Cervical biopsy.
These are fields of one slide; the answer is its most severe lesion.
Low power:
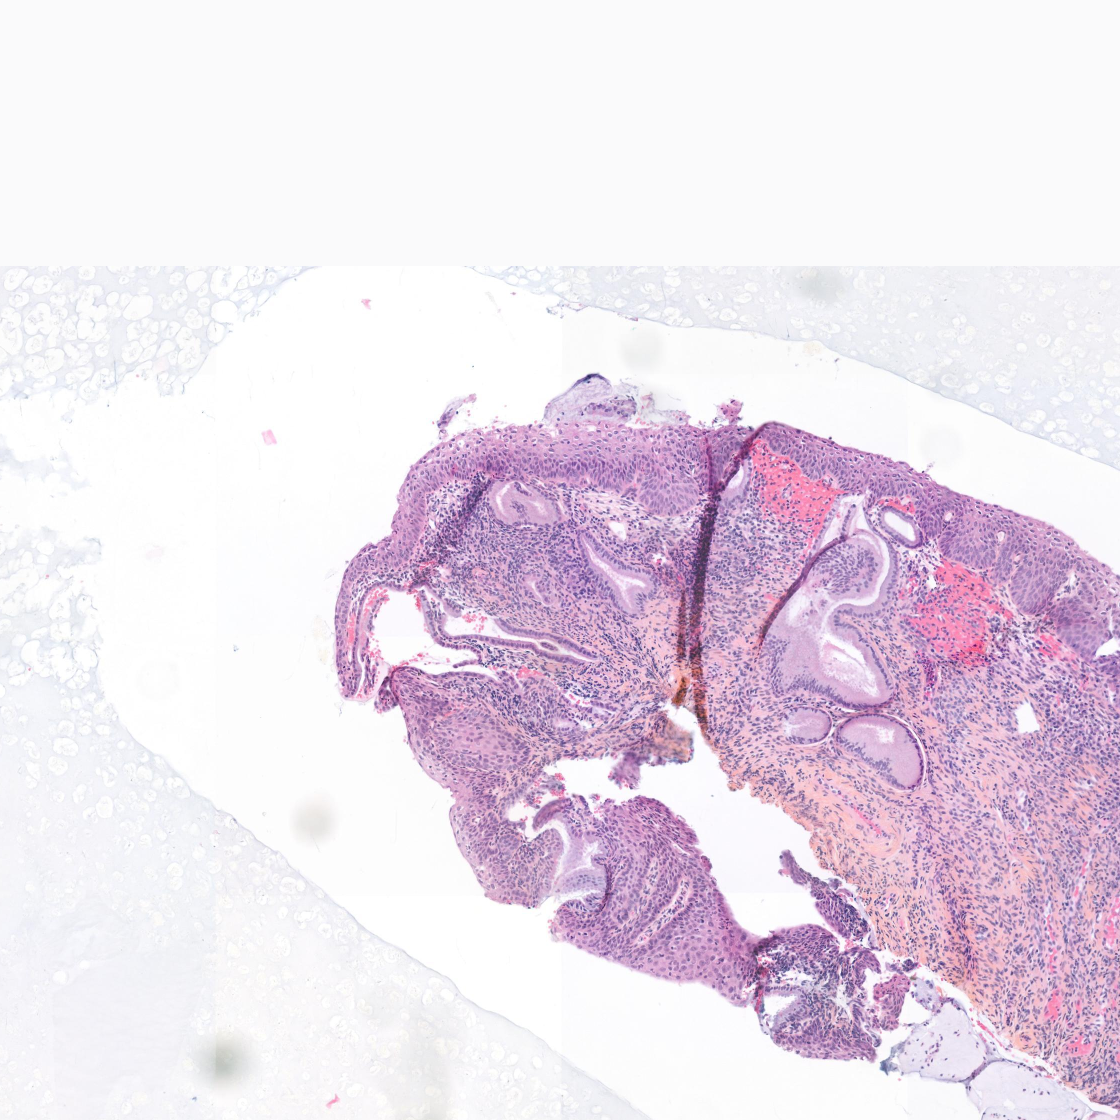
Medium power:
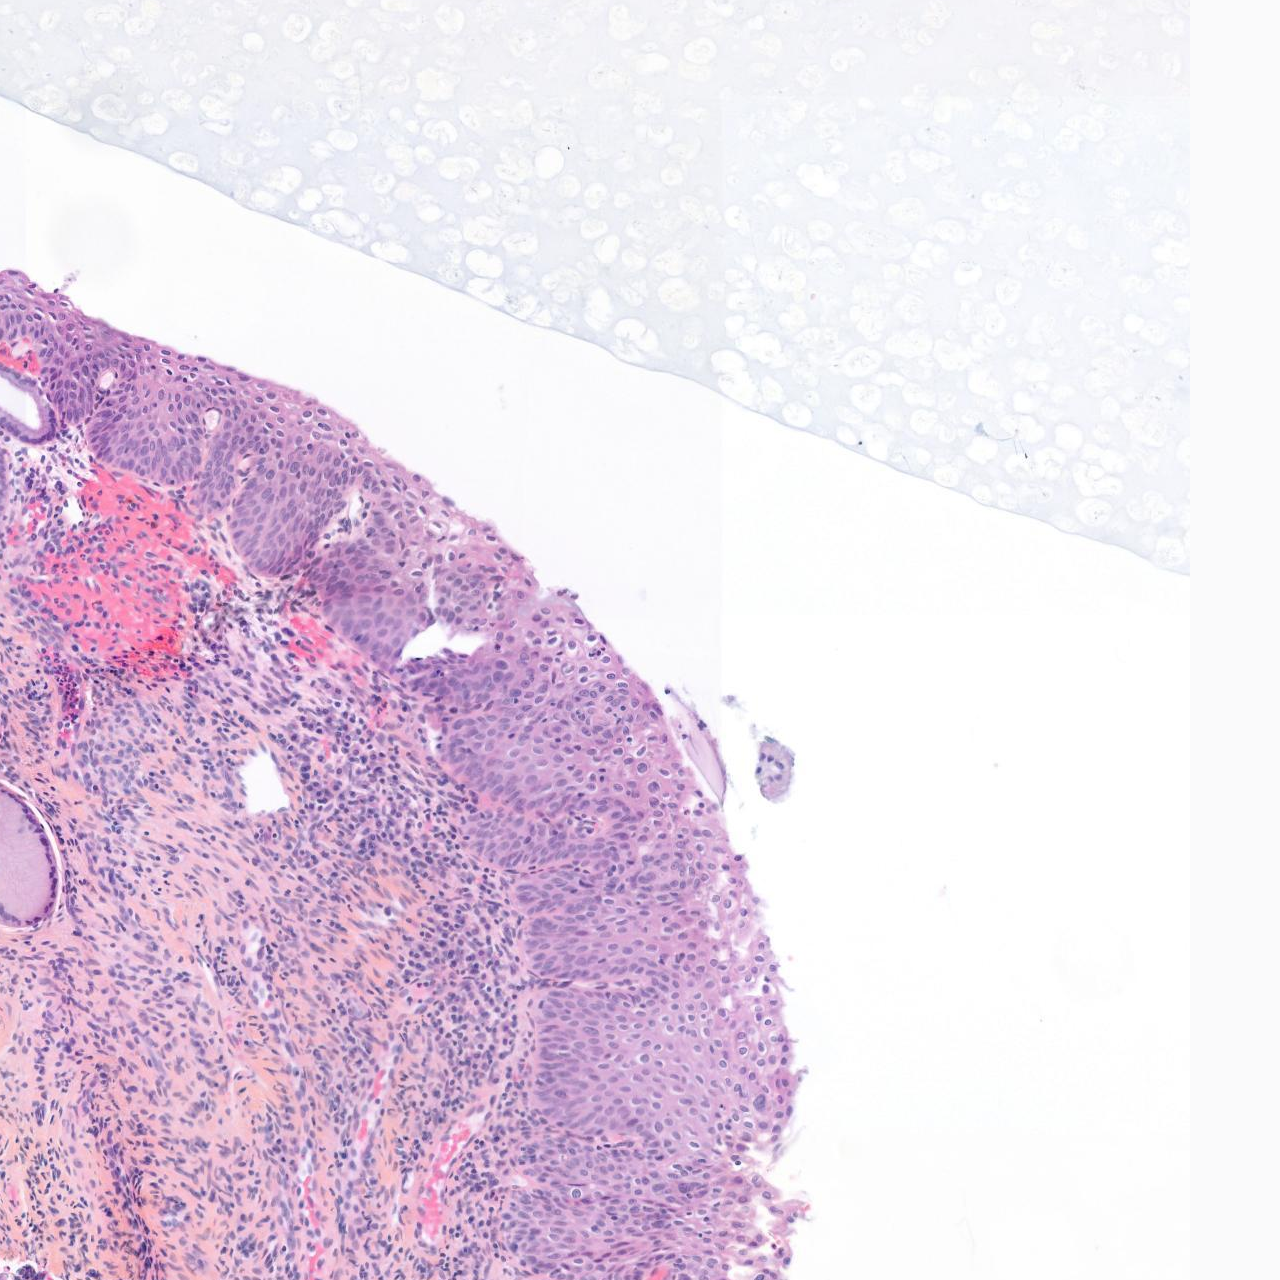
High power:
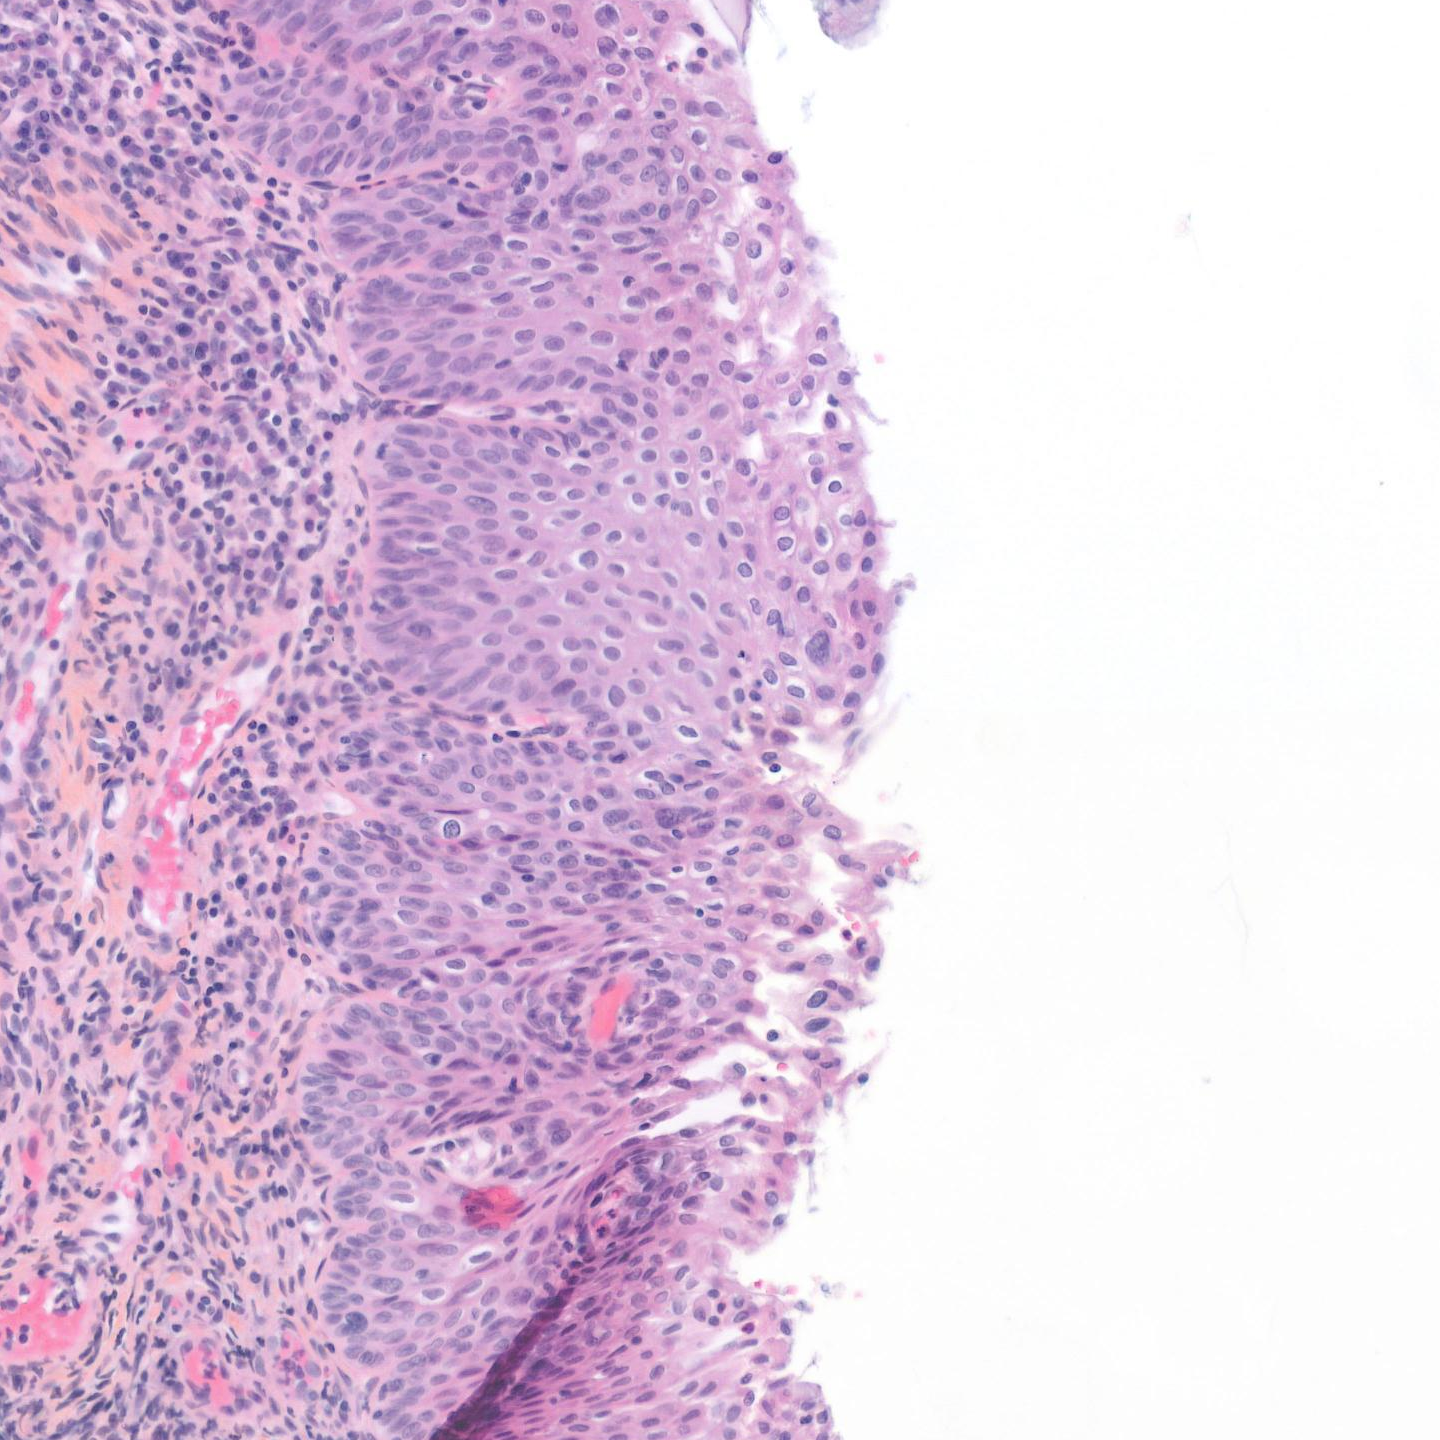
Slide grade: LSIL (low-grade squamous intraepithelial lesion).